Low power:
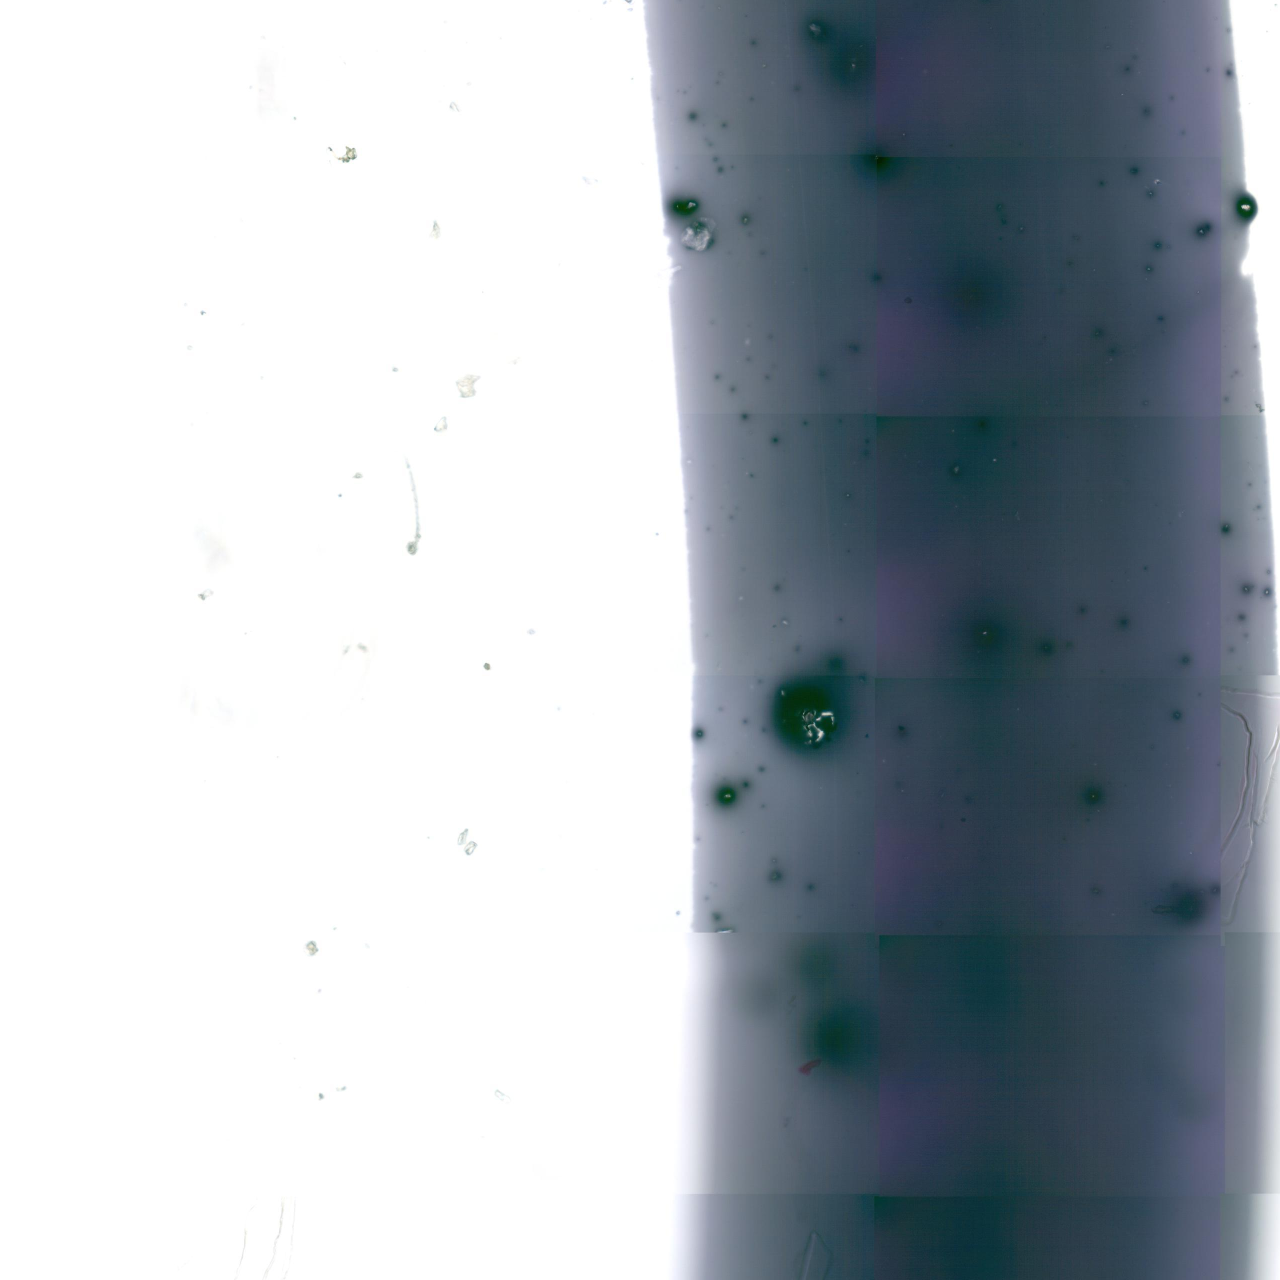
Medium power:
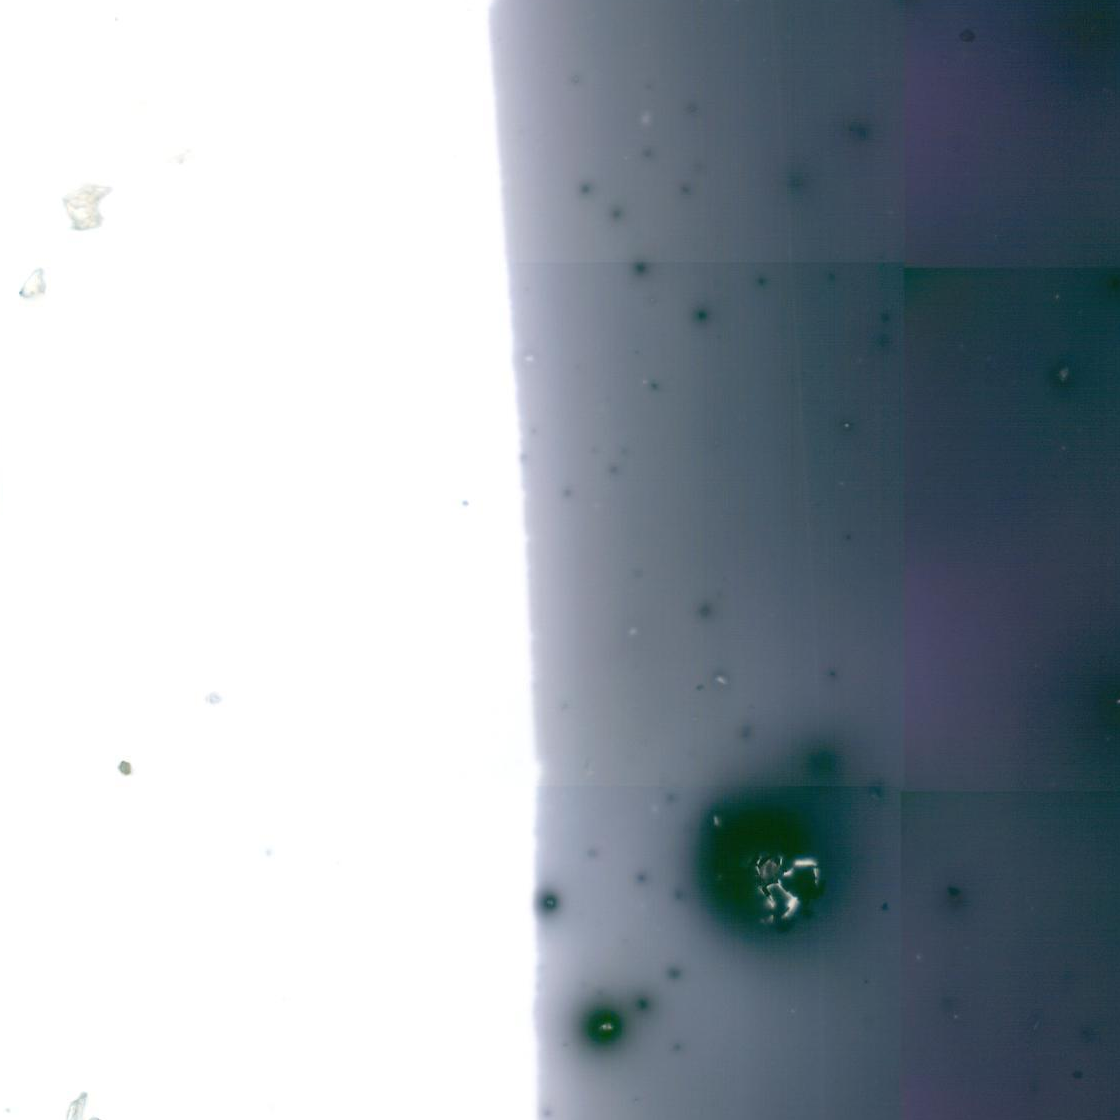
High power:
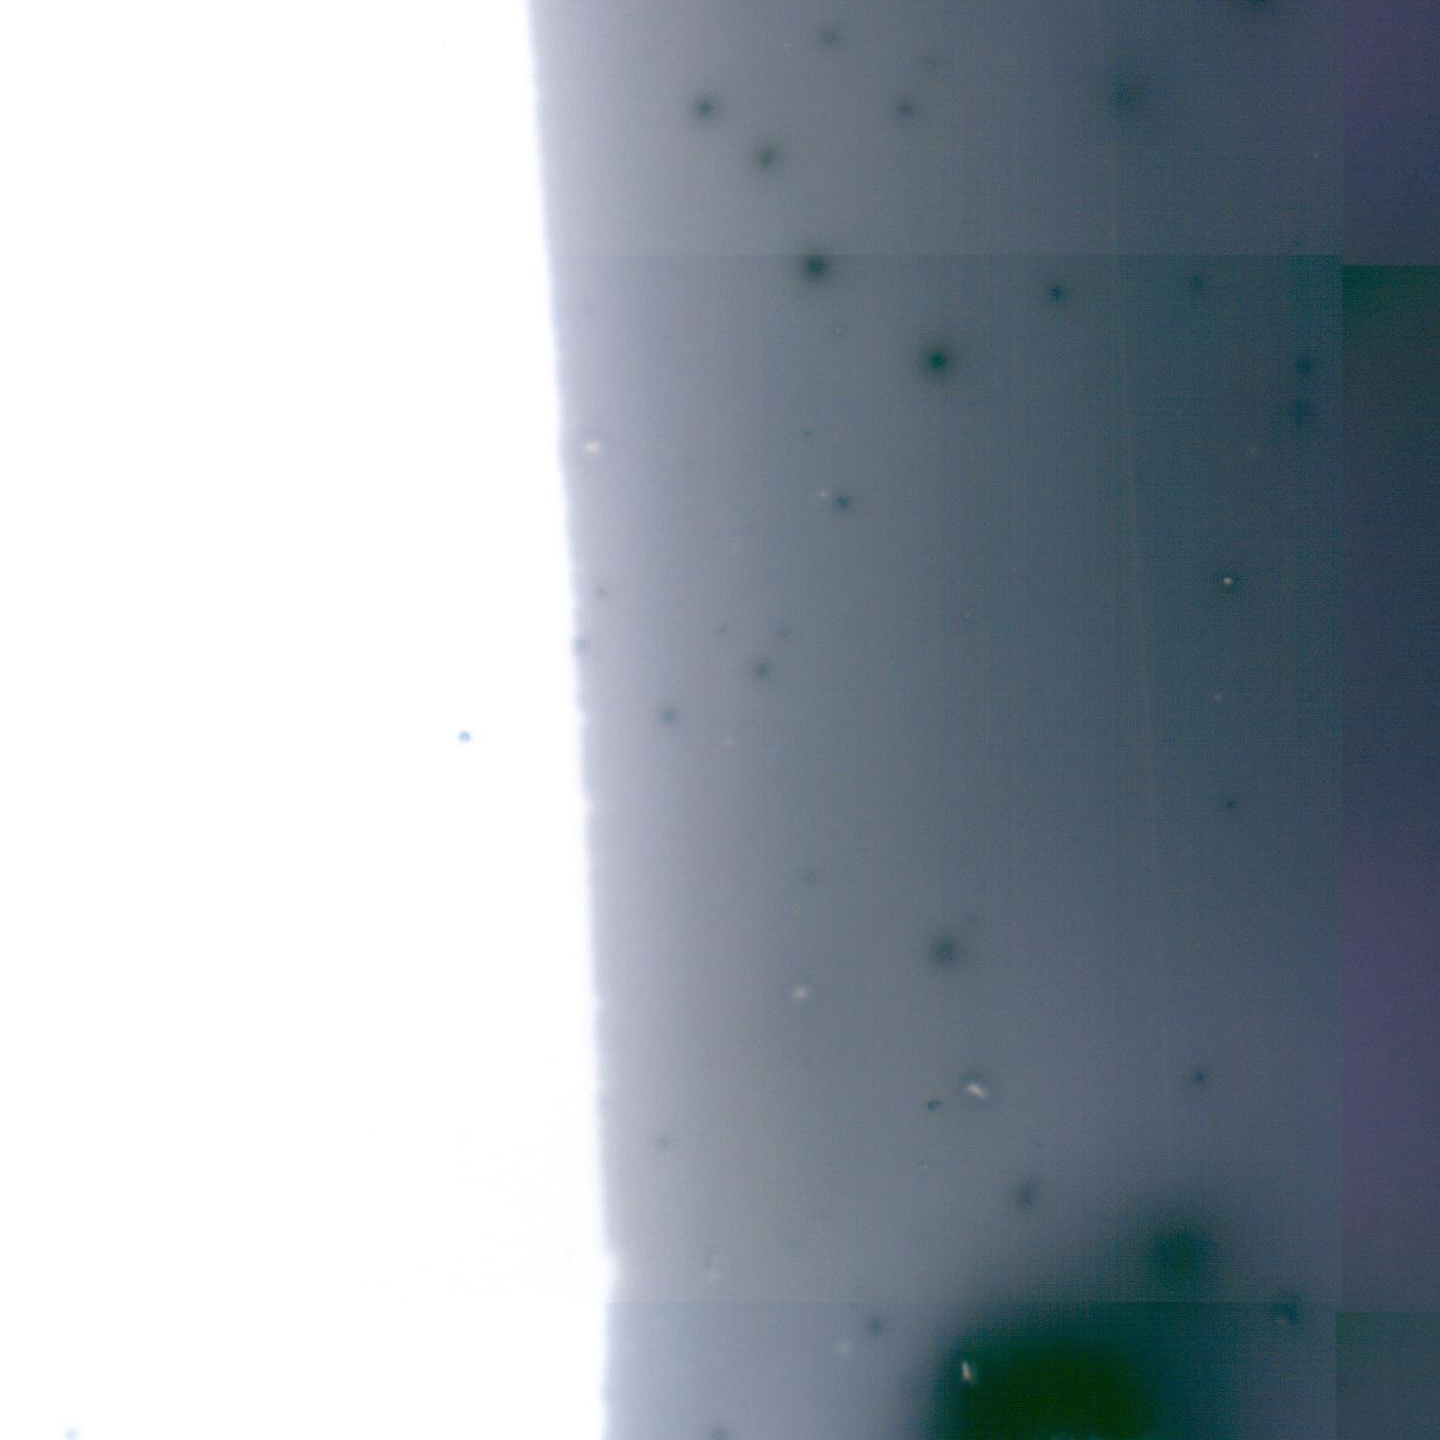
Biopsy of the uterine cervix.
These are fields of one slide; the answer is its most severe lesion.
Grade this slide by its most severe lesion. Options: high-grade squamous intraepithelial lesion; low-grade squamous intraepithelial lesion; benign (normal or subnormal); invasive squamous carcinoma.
Benign (normal or subnormal).